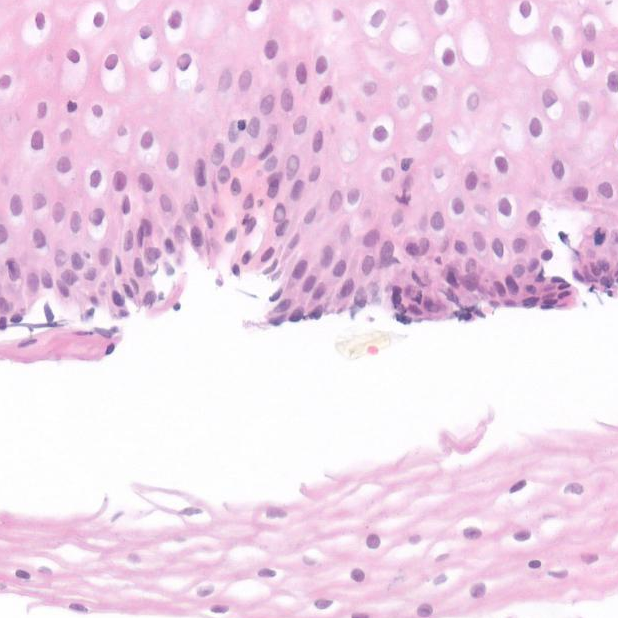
Cervical biopsy.
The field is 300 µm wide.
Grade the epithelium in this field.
Benign.